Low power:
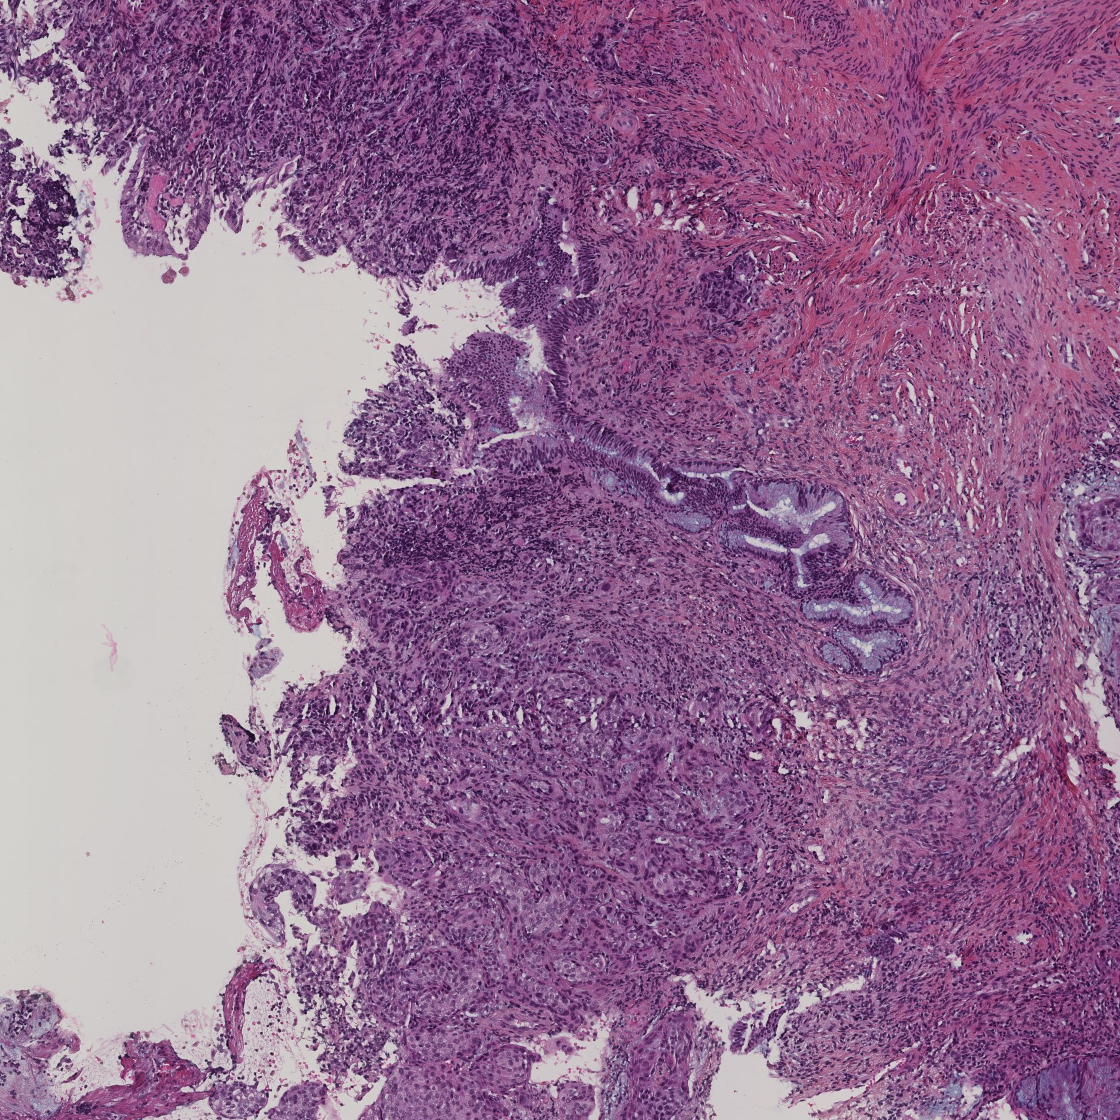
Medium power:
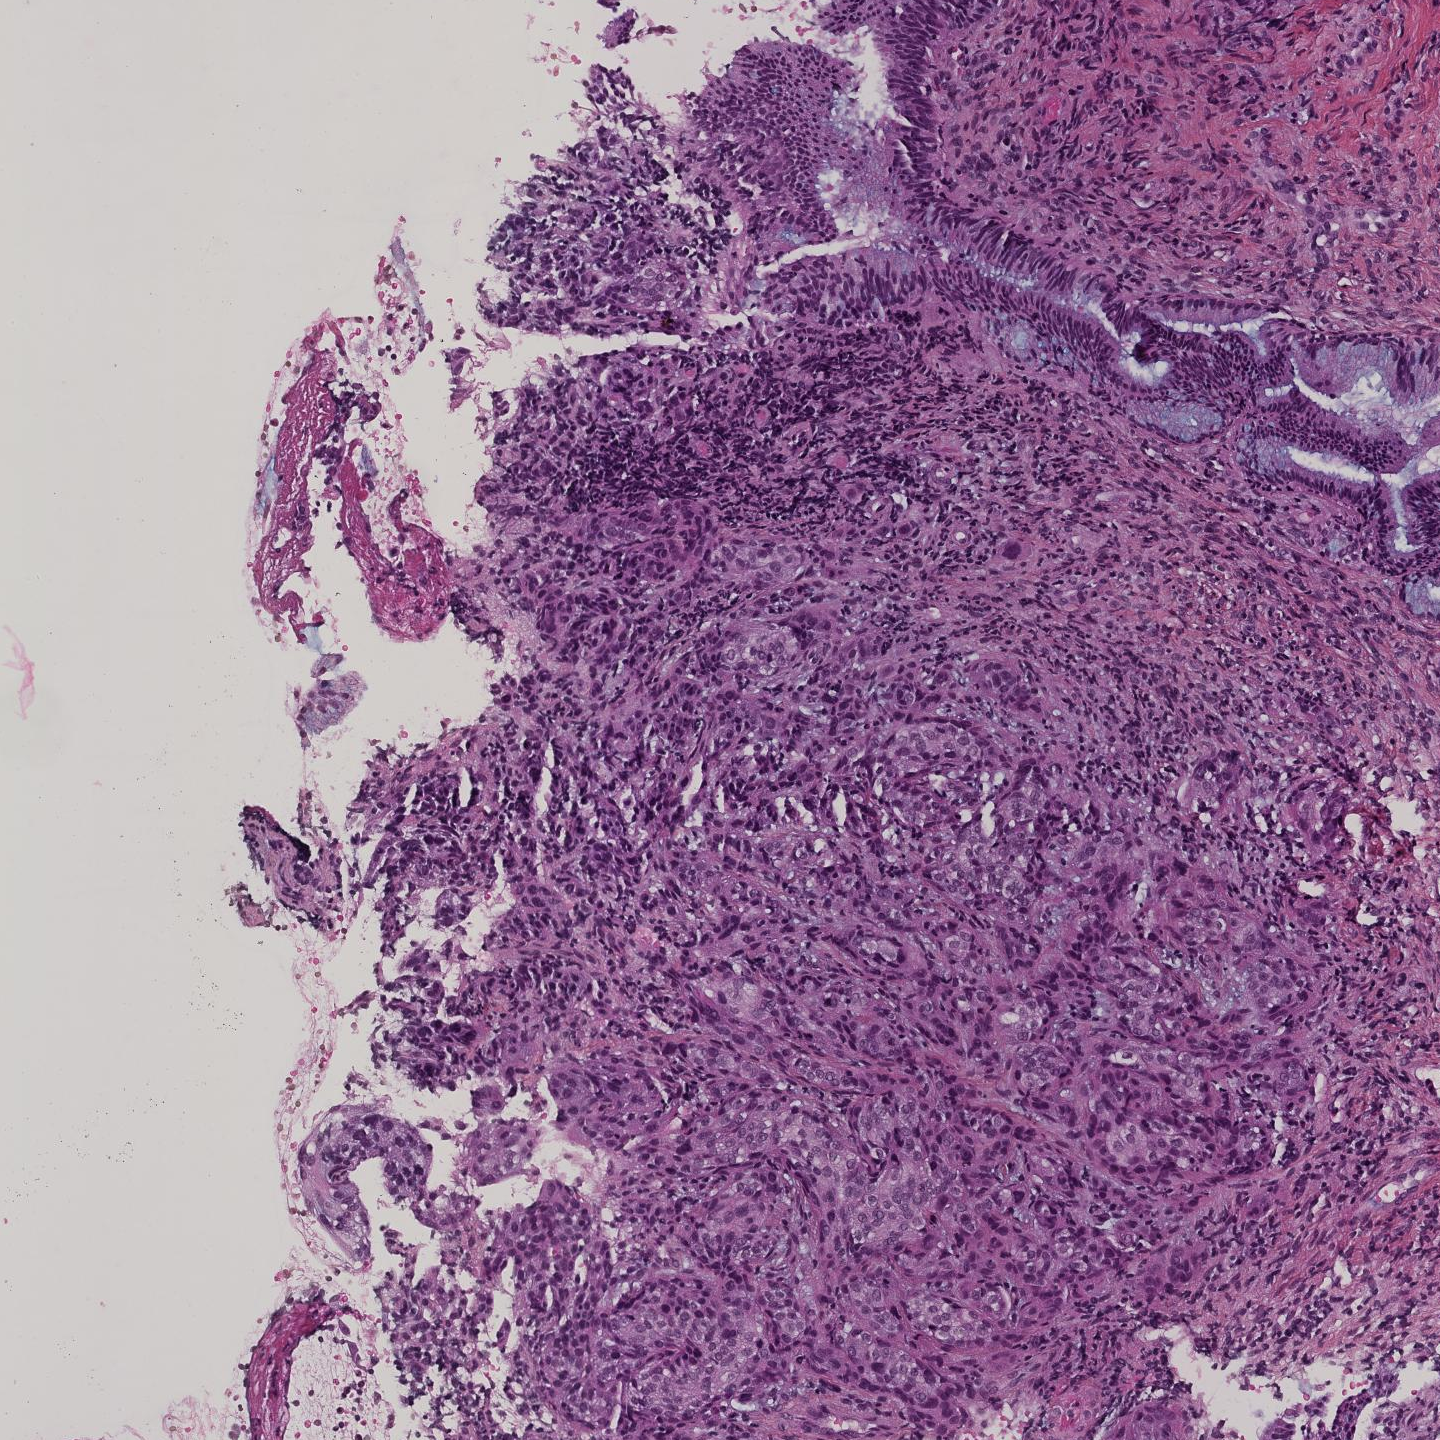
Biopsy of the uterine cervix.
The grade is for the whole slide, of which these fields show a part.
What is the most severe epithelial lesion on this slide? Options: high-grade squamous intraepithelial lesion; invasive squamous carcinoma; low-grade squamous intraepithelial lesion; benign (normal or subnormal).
Invasive squamous carcinoma.